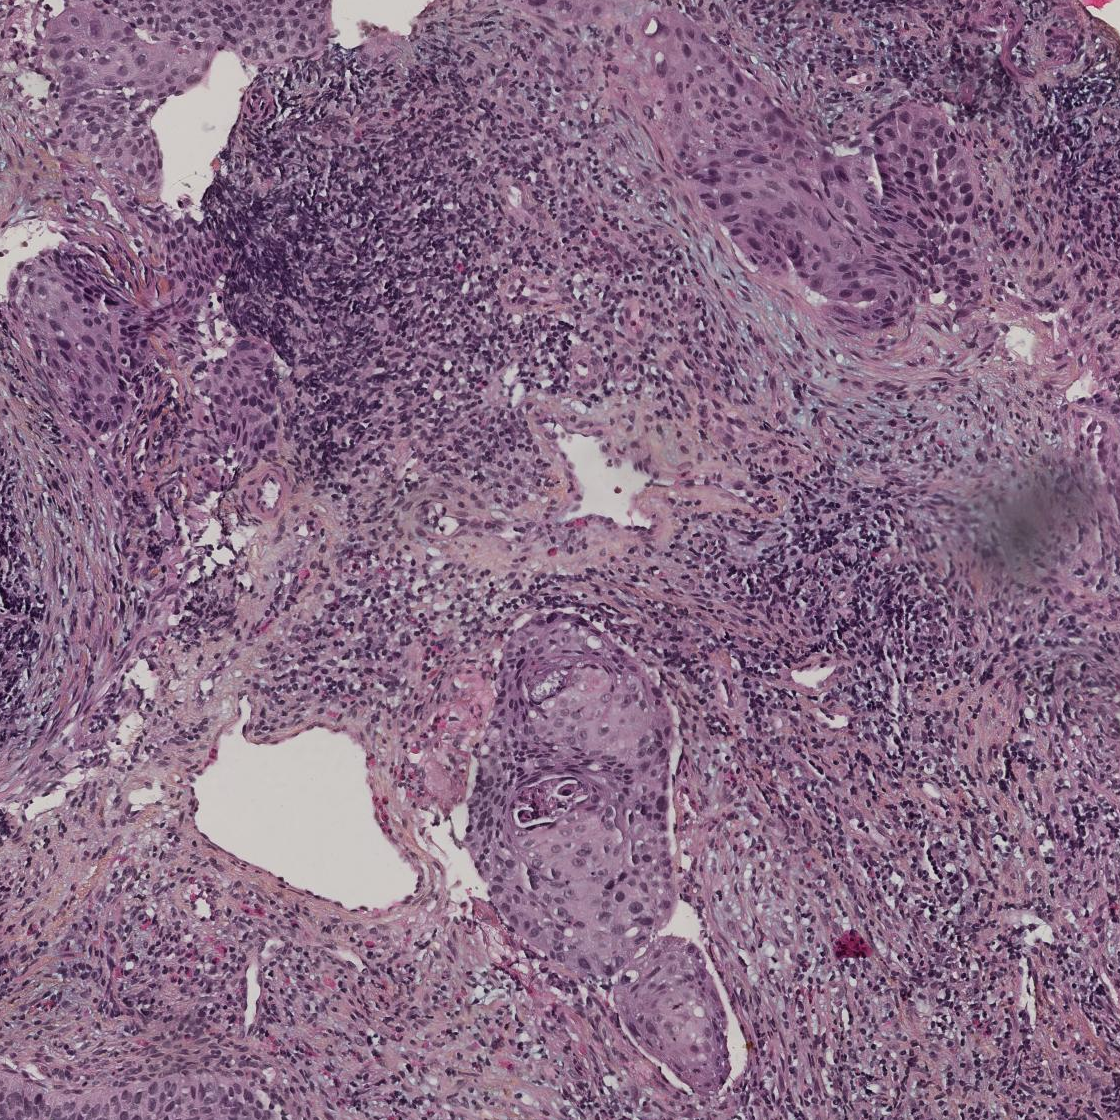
Biopsy of the uterine cervix.
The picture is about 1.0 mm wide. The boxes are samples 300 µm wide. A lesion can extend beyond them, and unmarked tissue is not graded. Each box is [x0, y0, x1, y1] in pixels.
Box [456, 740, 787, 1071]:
Invasive squamous carcinoma.
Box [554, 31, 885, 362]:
Invasive squamous carcinoma.